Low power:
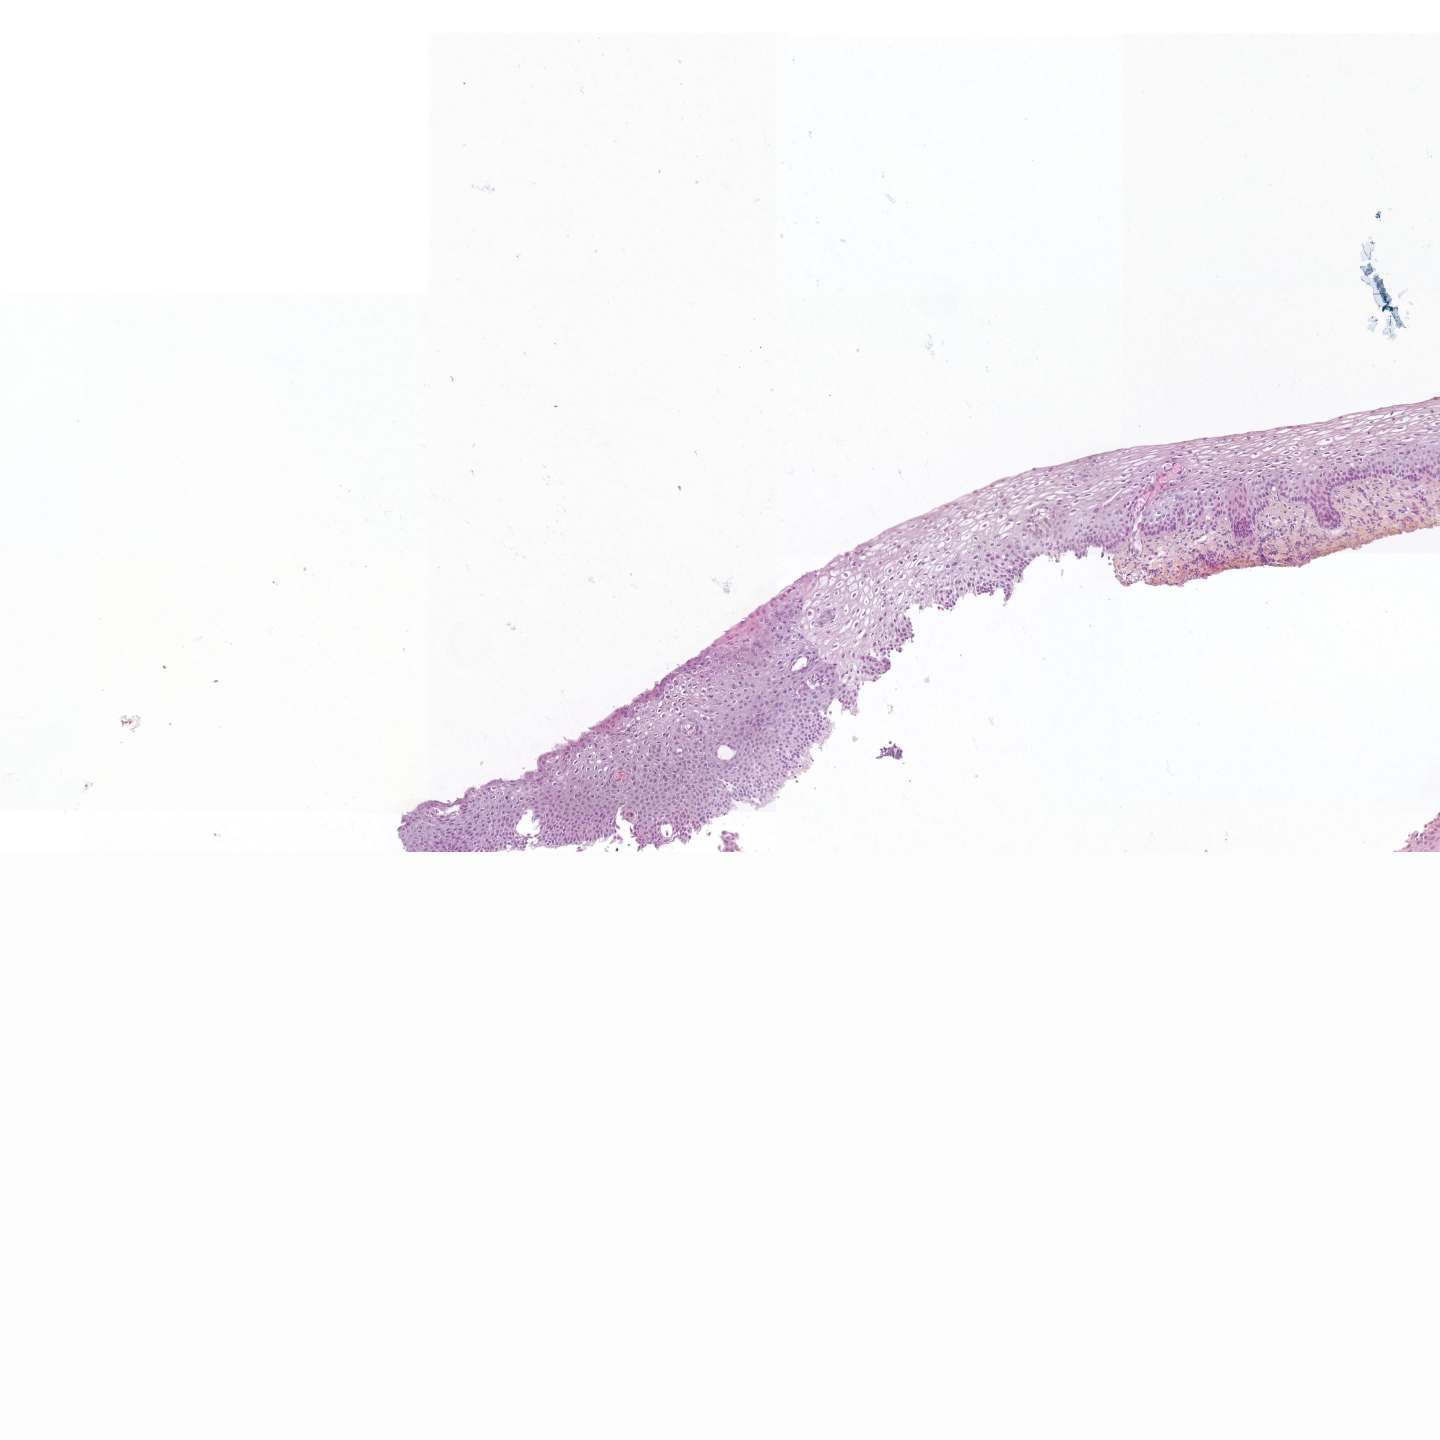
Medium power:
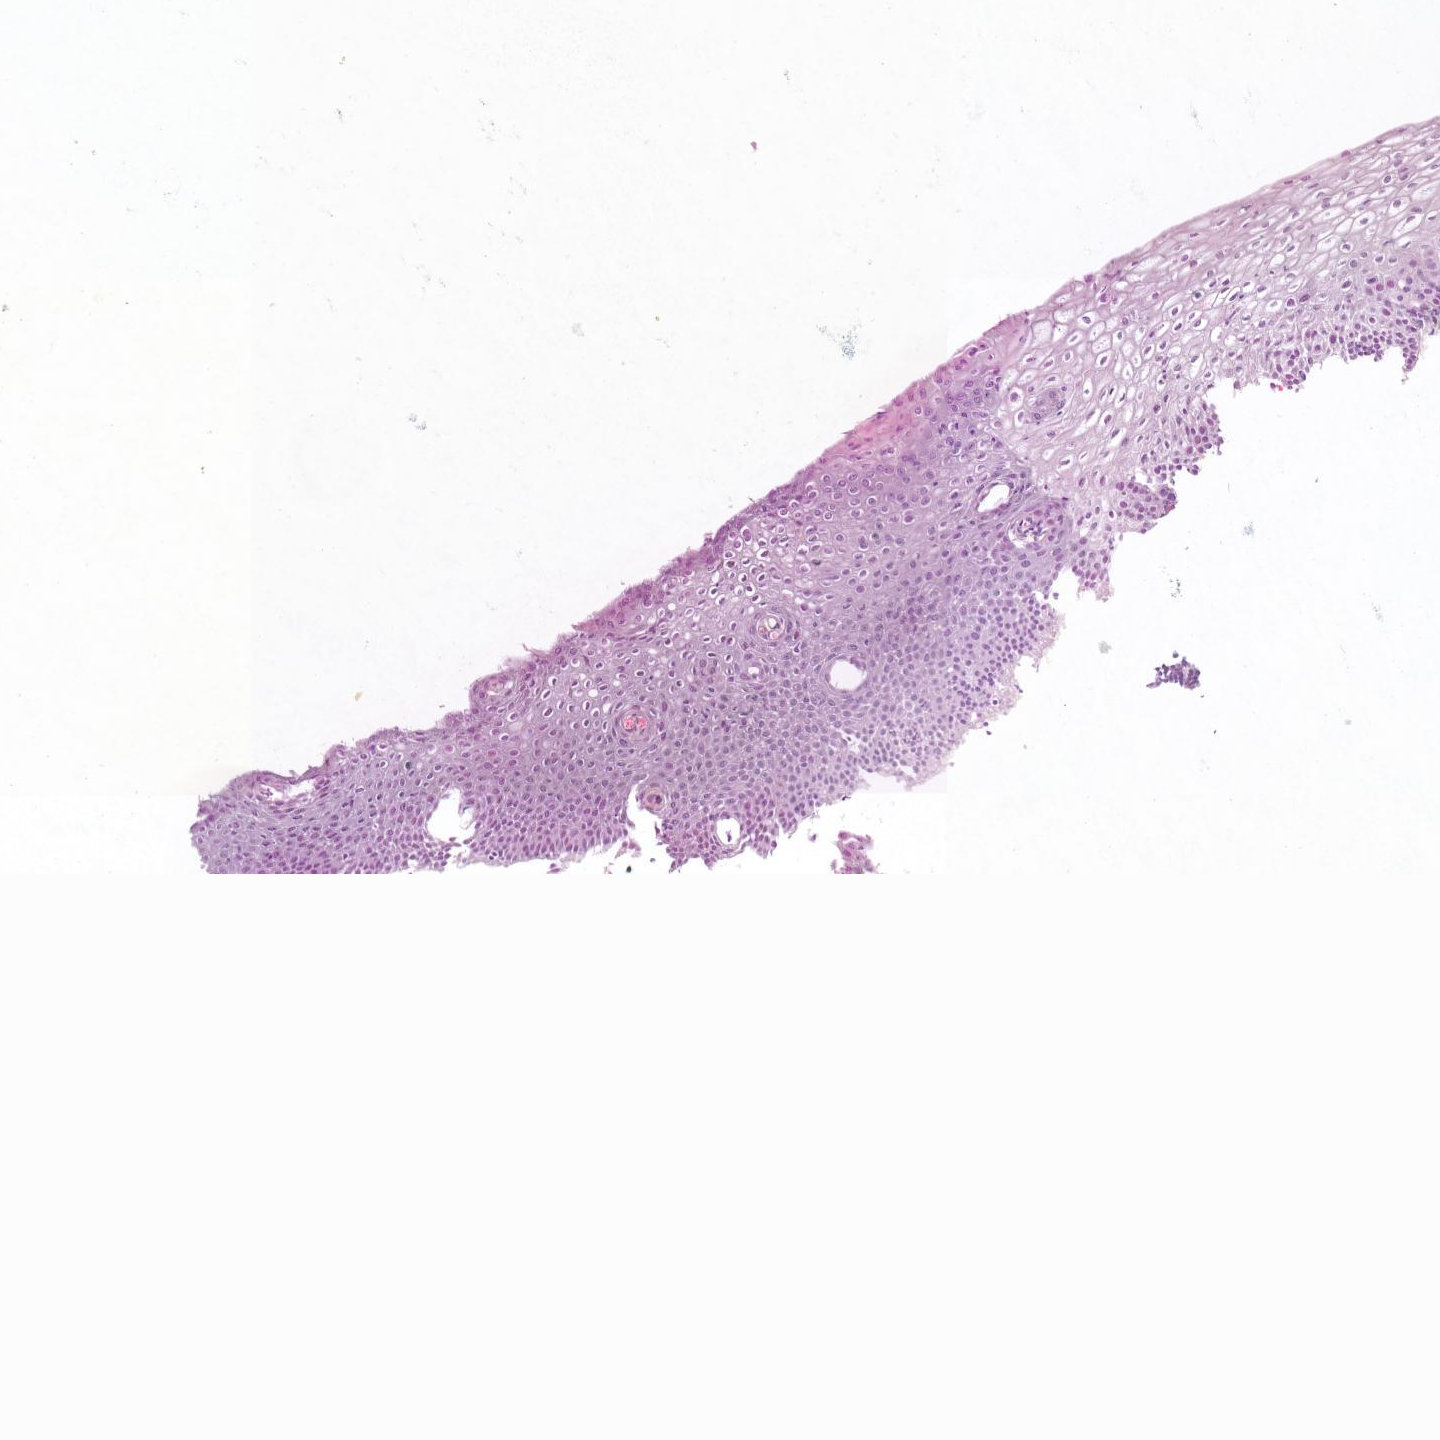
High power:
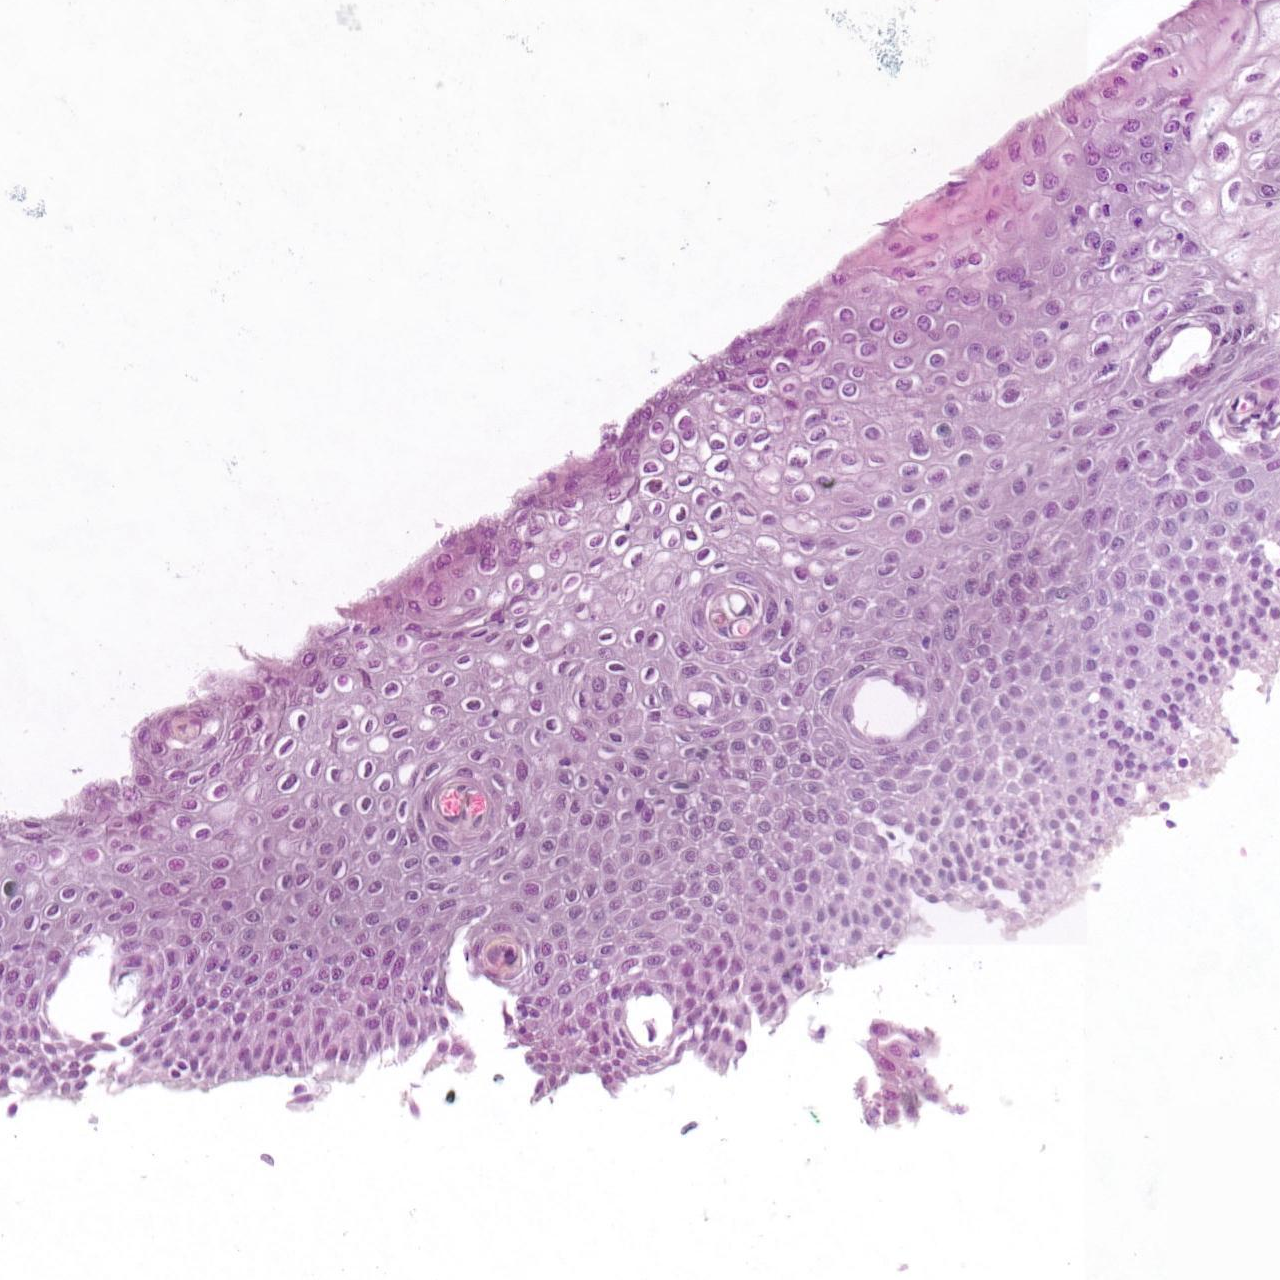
Biopsy of the uterine cervix.
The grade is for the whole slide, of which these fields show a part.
Slide grade: low-grade squamous intraepithelial lesion.